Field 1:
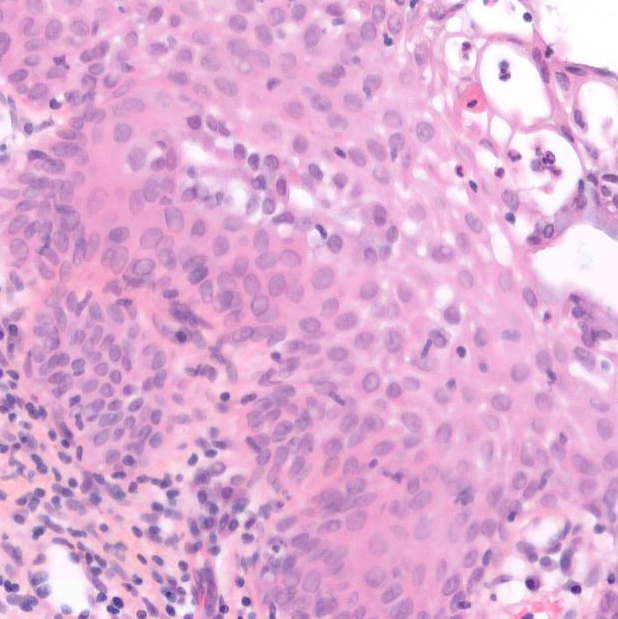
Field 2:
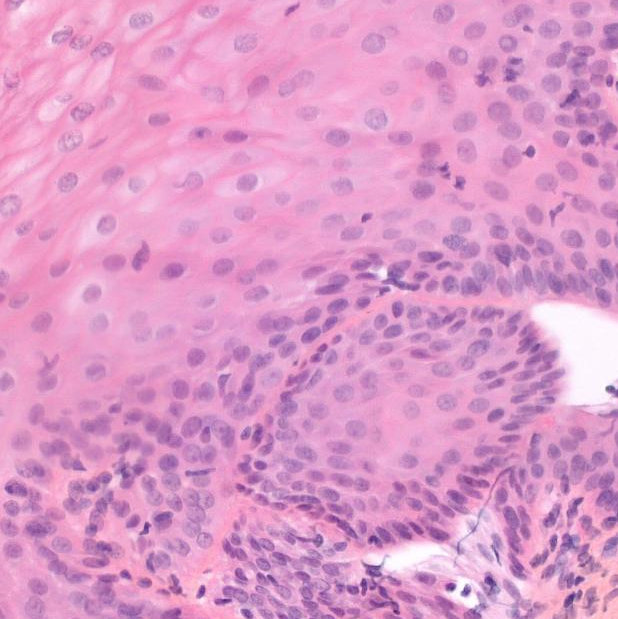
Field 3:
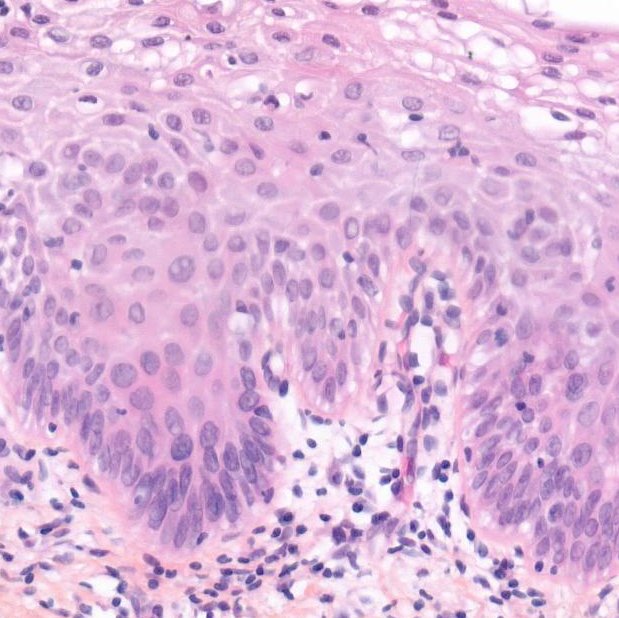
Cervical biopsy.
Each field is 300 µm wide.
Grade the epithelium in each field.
Field 1: benign.
Field 2: benign.
Field 3: benign.